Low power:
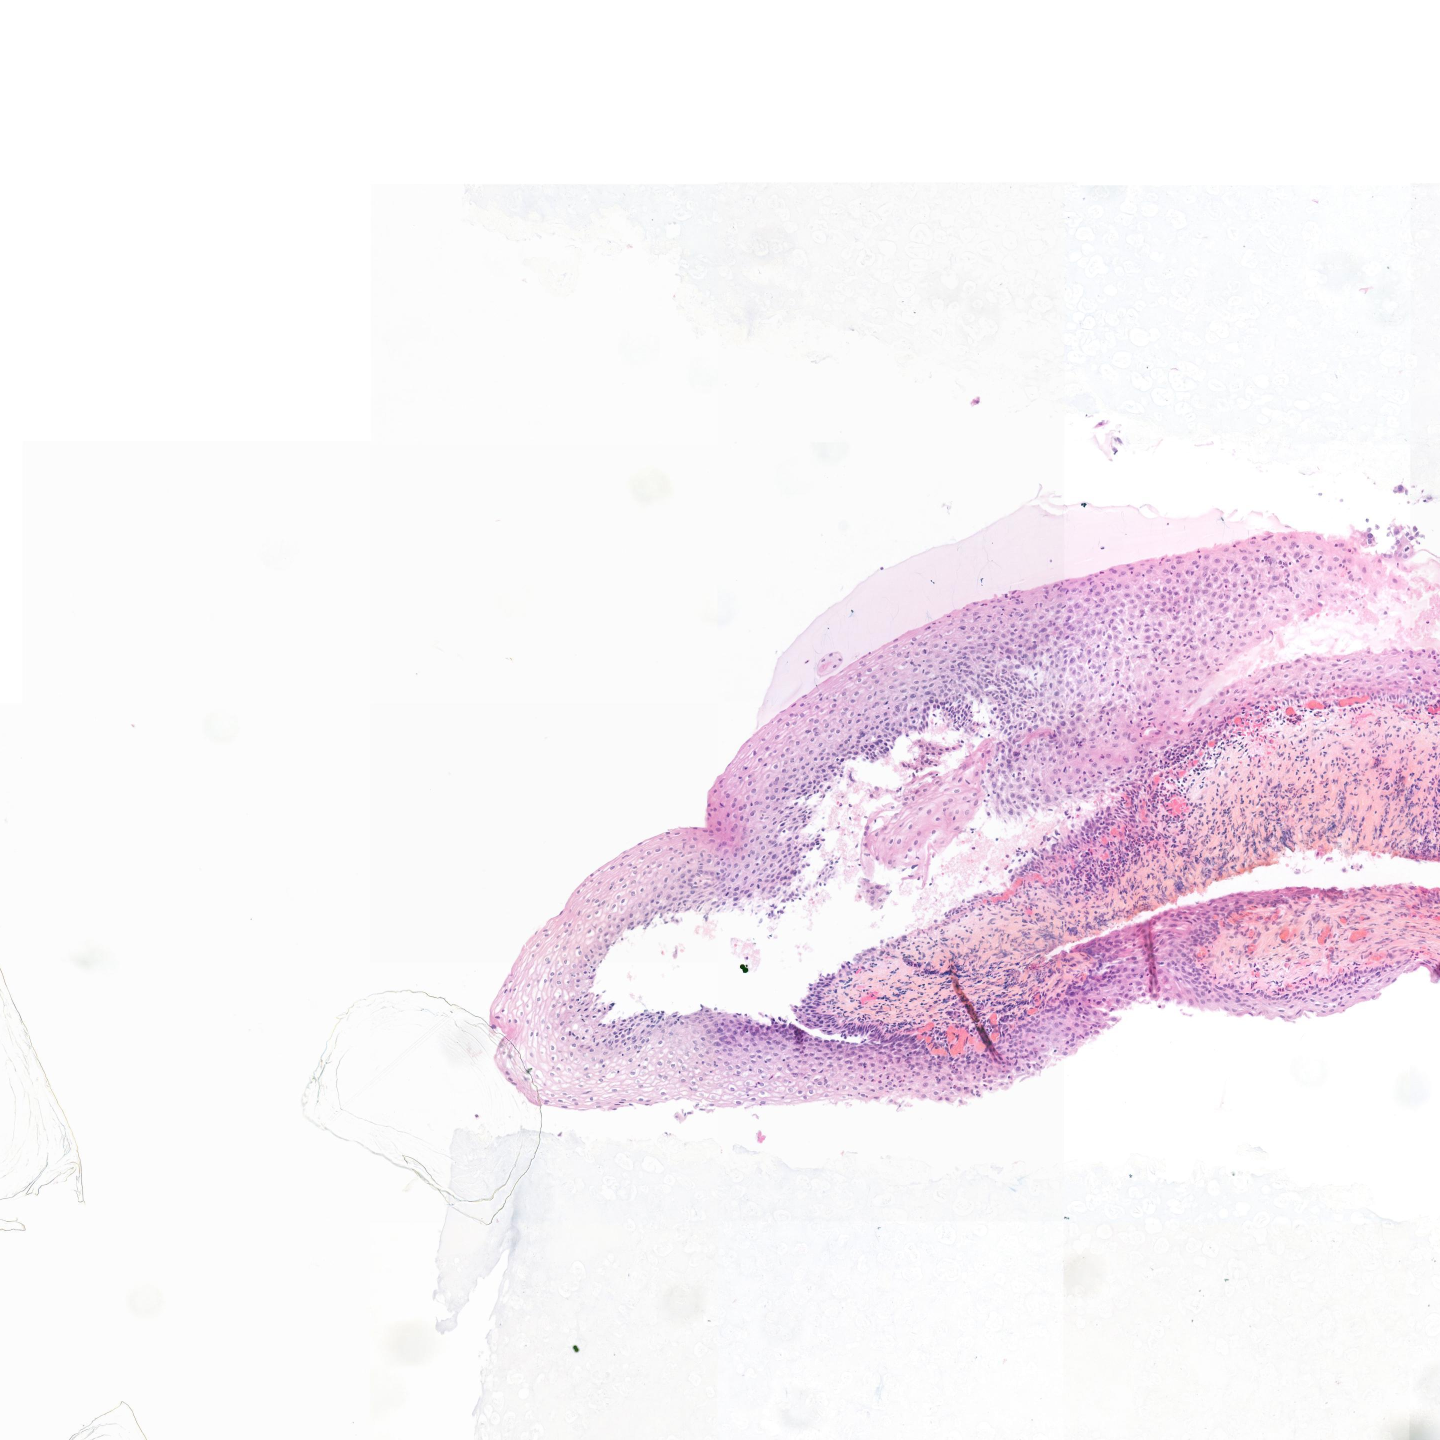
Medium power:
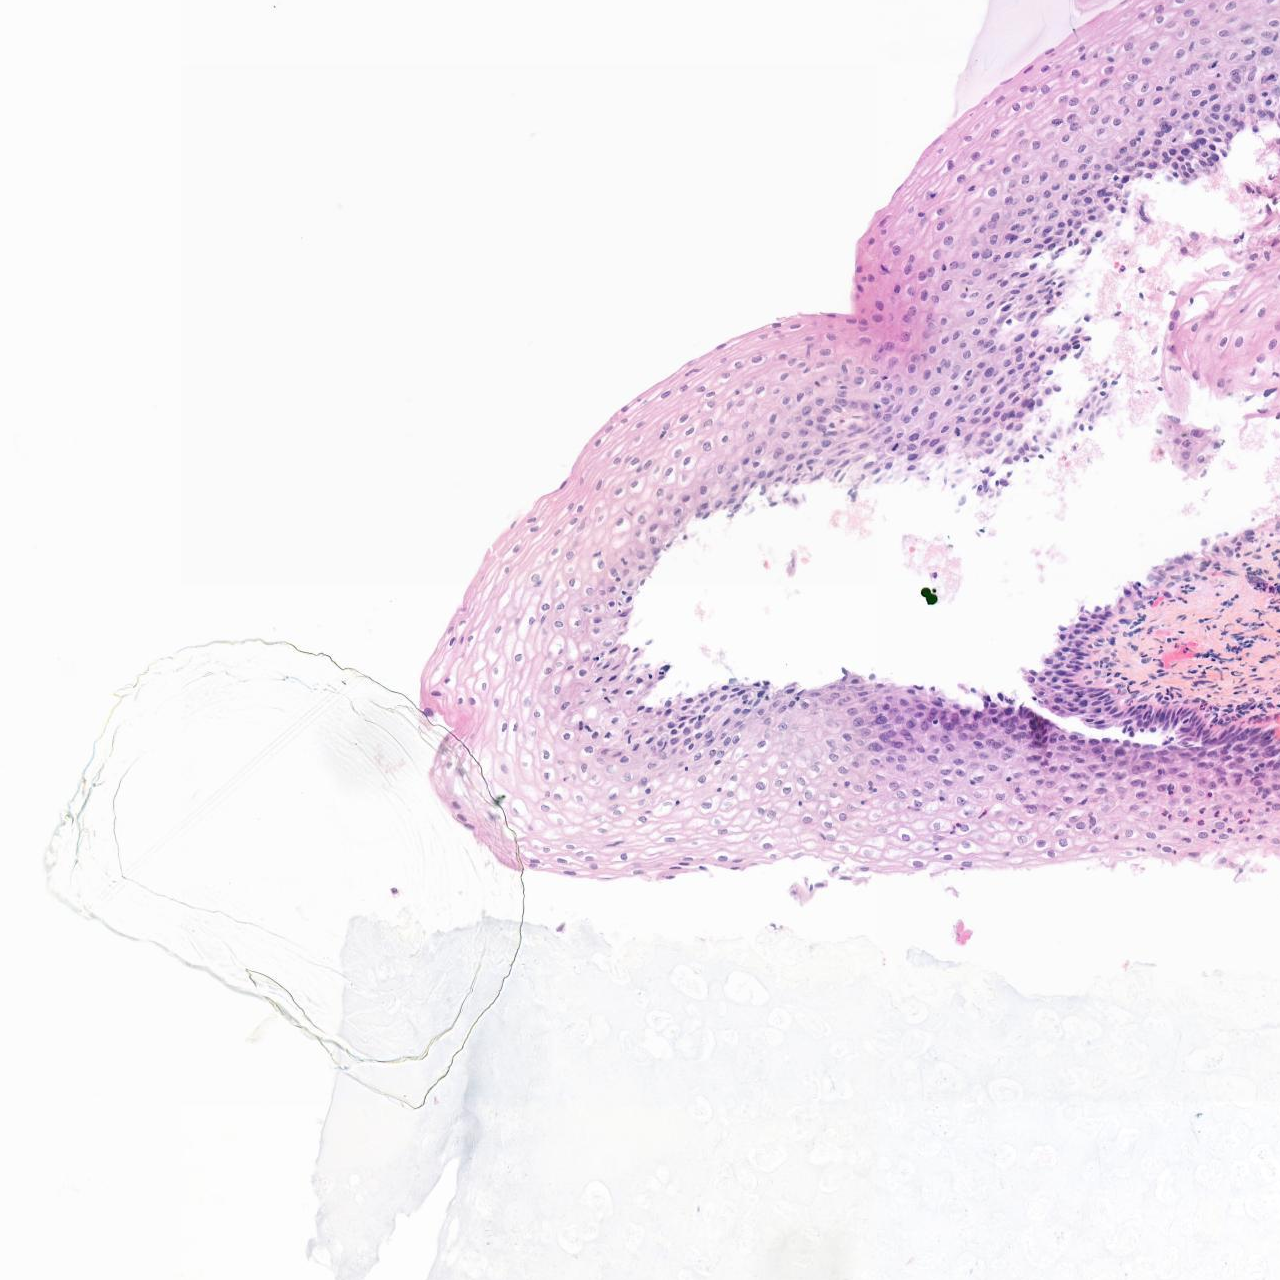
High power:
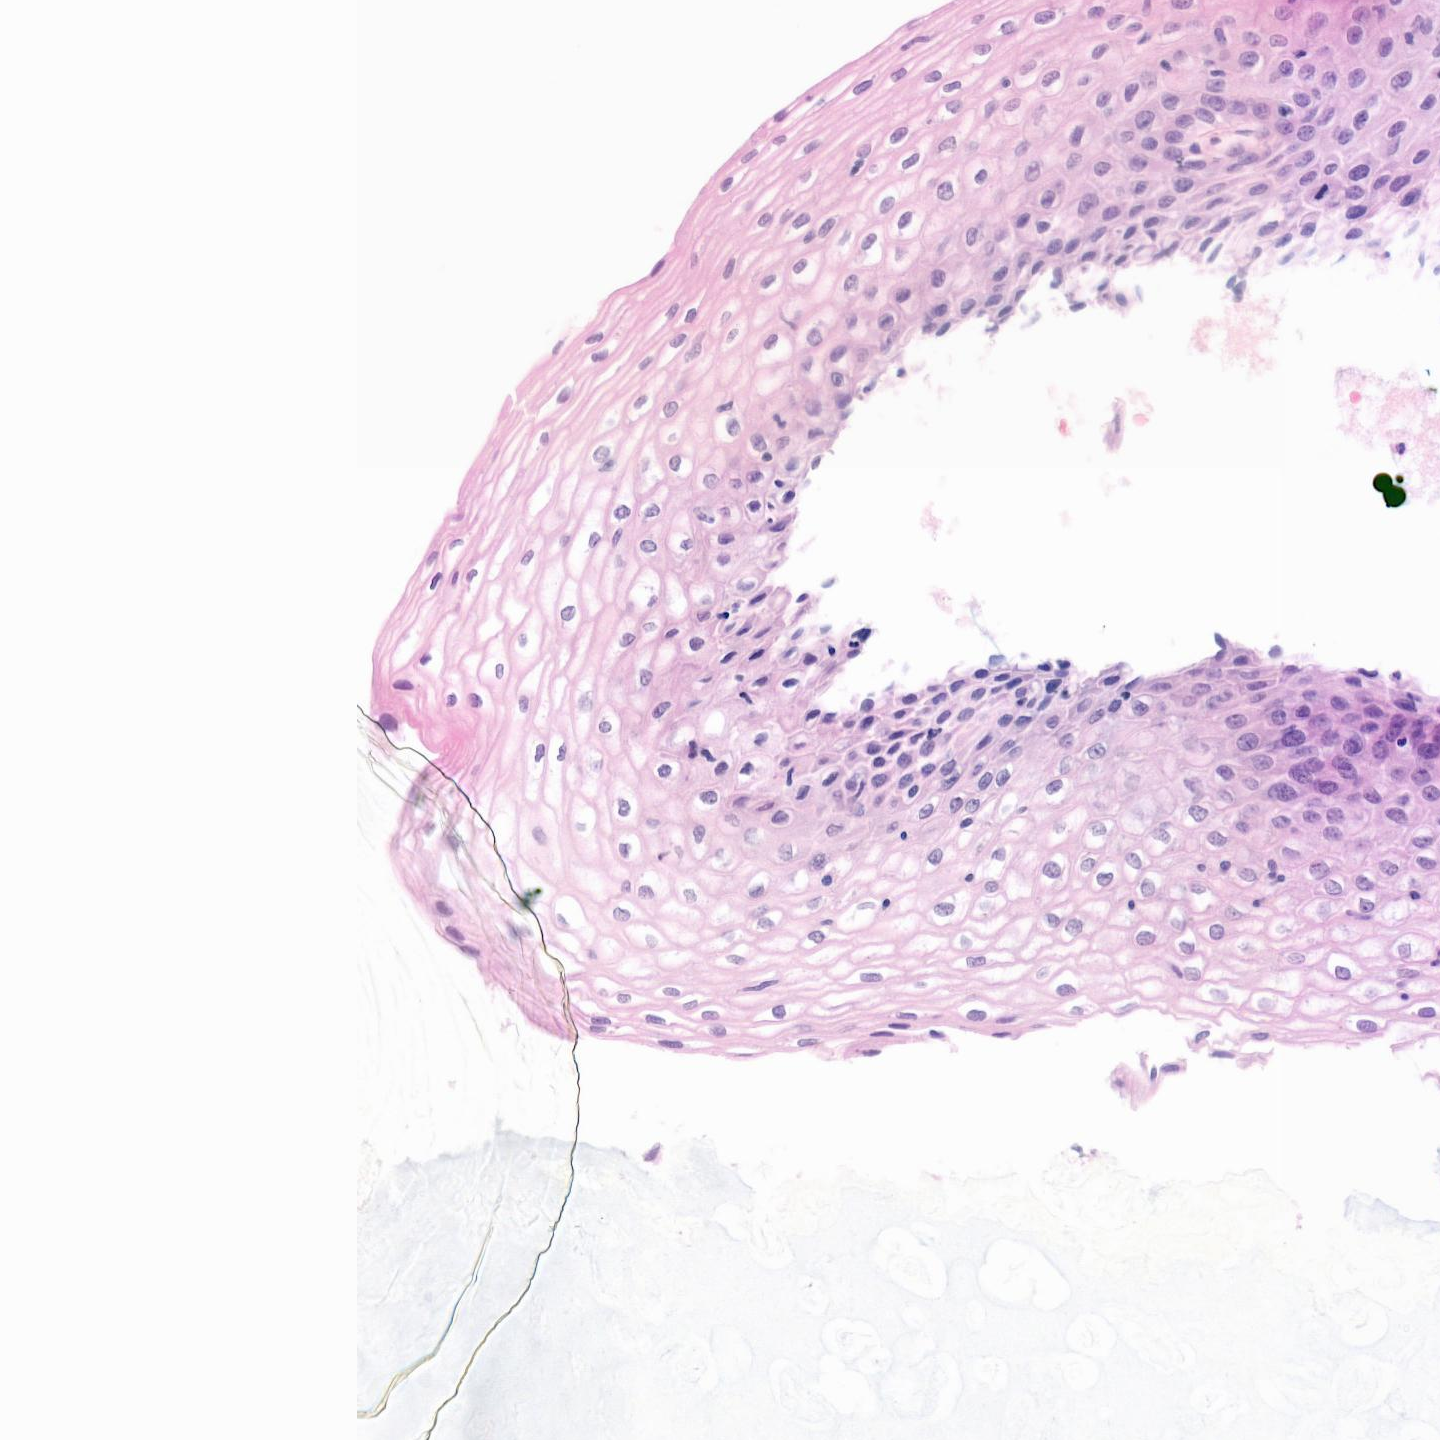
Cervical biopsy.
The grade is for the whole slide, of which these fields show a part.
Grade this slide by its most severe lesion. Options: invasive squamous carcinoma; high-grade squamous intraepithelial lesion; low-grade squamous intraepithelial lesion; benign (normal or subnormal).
Benign (normal or subnormal).